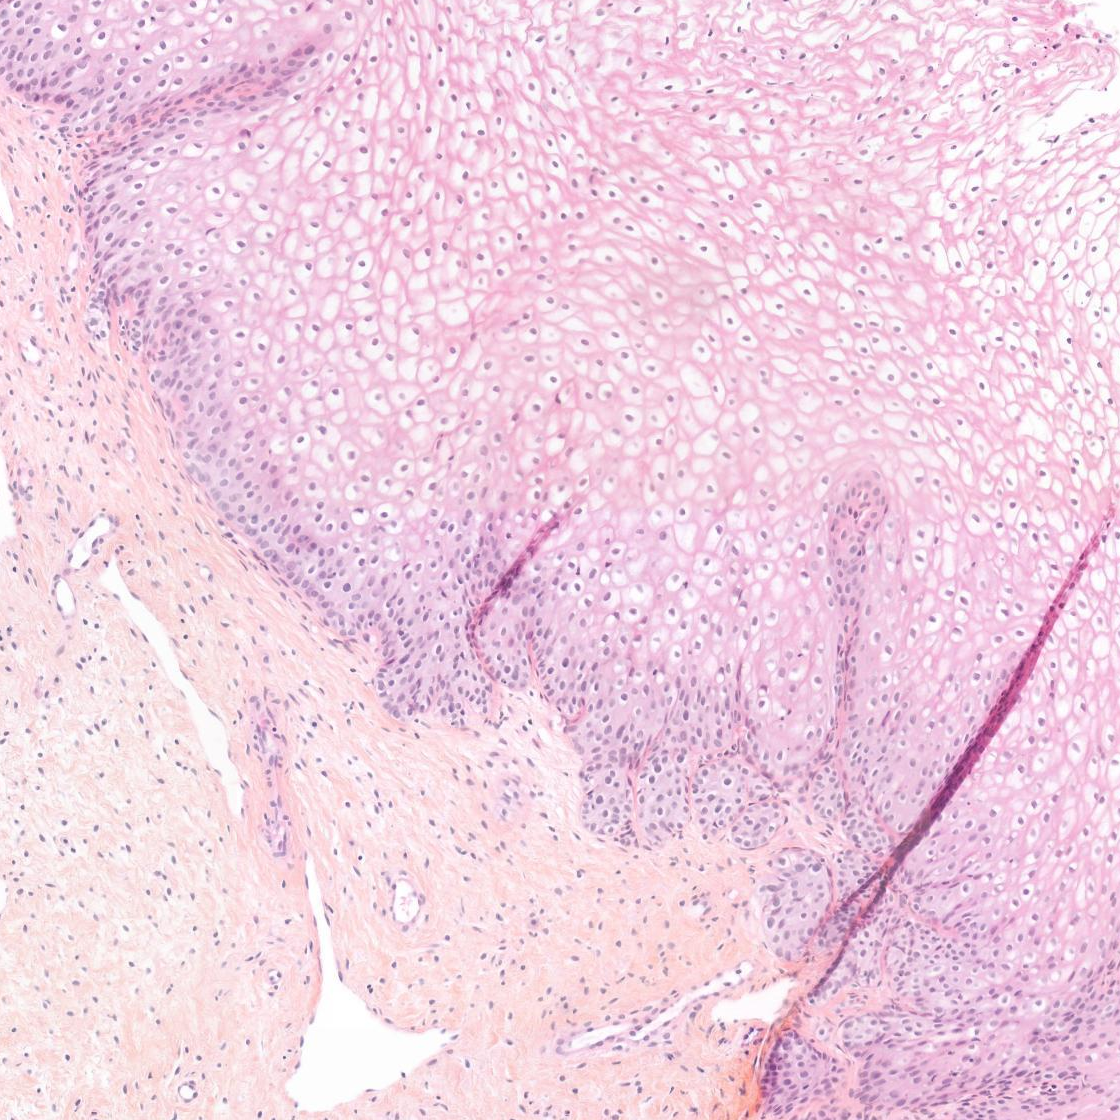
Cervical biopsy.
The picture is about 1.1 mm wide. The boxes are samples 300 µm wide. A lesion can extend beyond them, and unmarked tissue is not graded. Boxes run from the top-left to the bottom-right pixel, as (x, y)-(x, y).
Benign (normal or subnormal): (0, 56)-(272, 365); (210, 416)-(520, 725); (590, 704)-(900, 1013)